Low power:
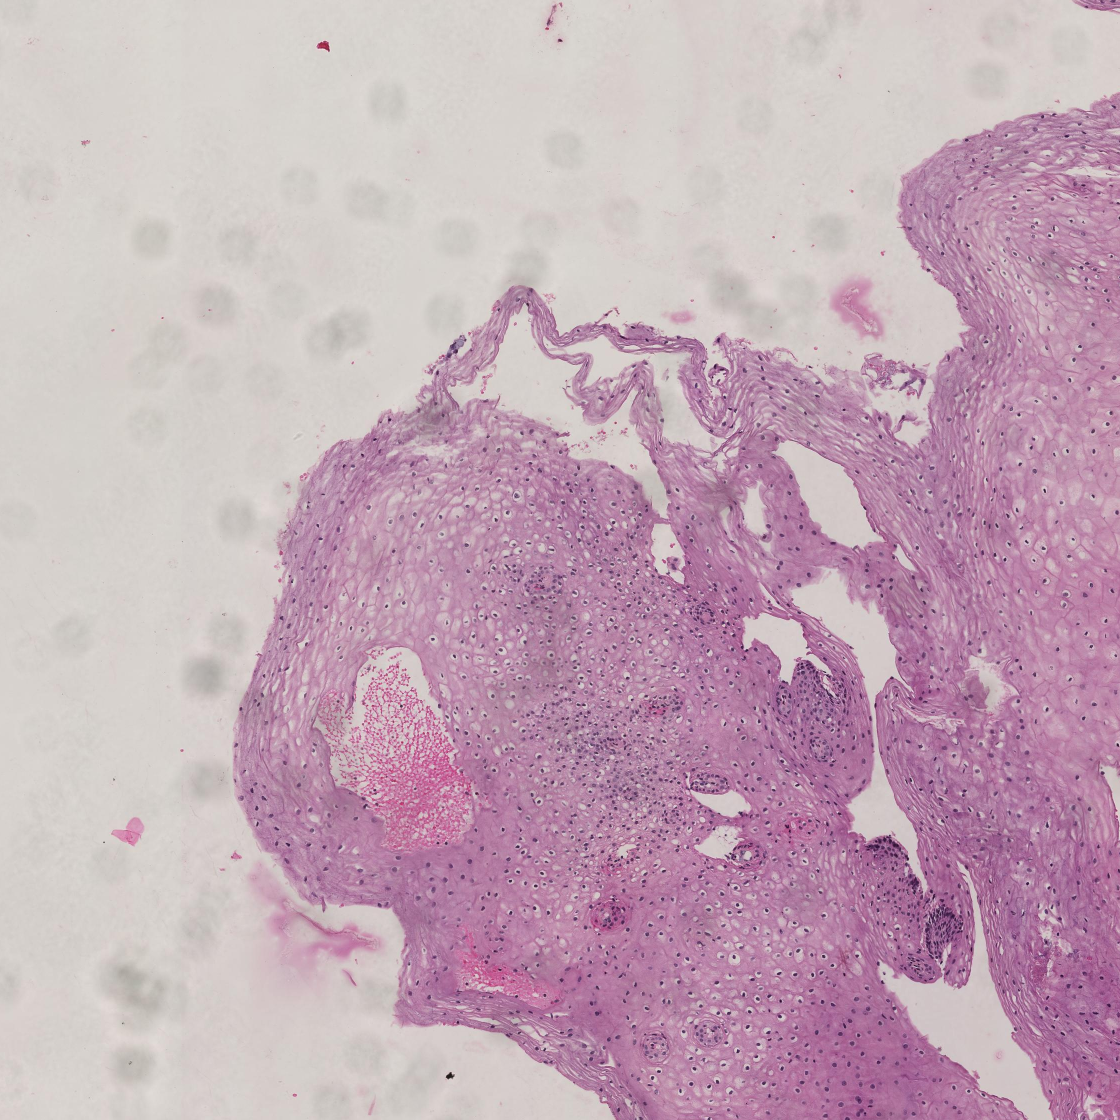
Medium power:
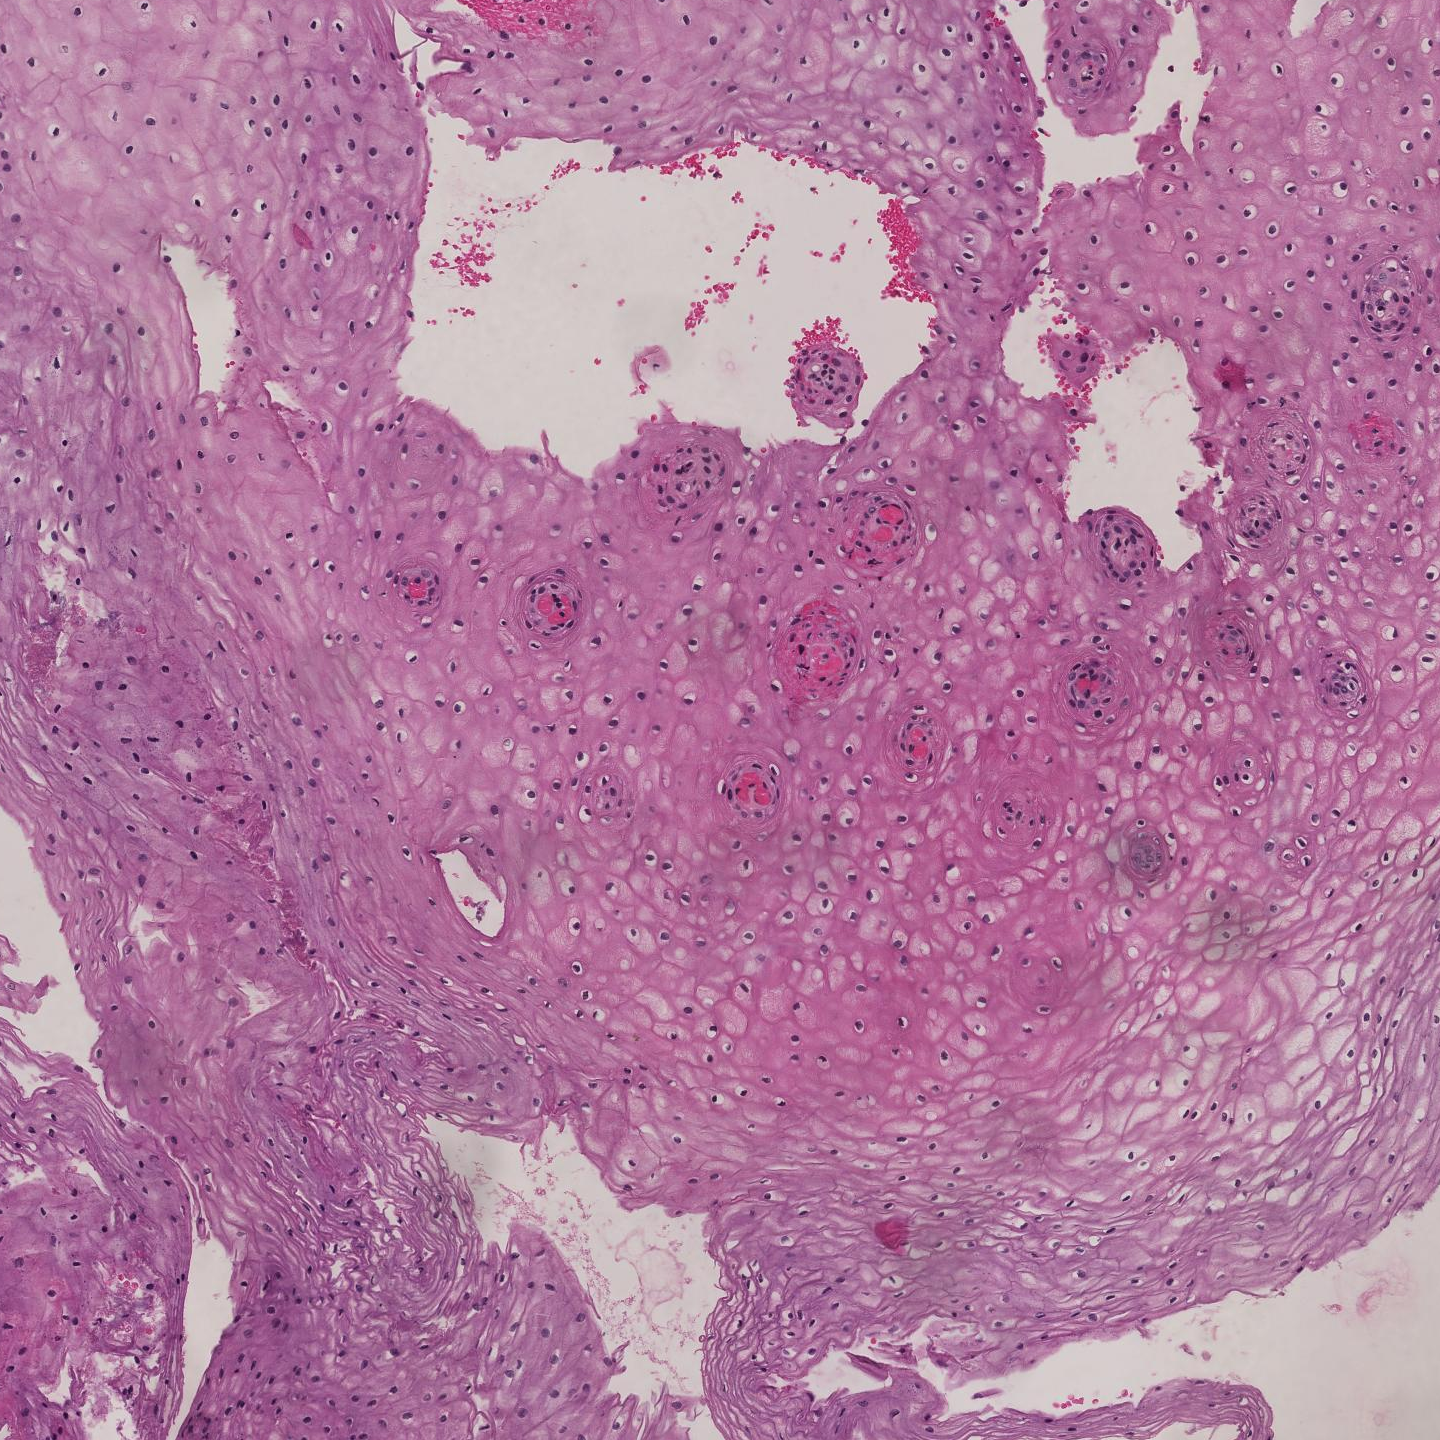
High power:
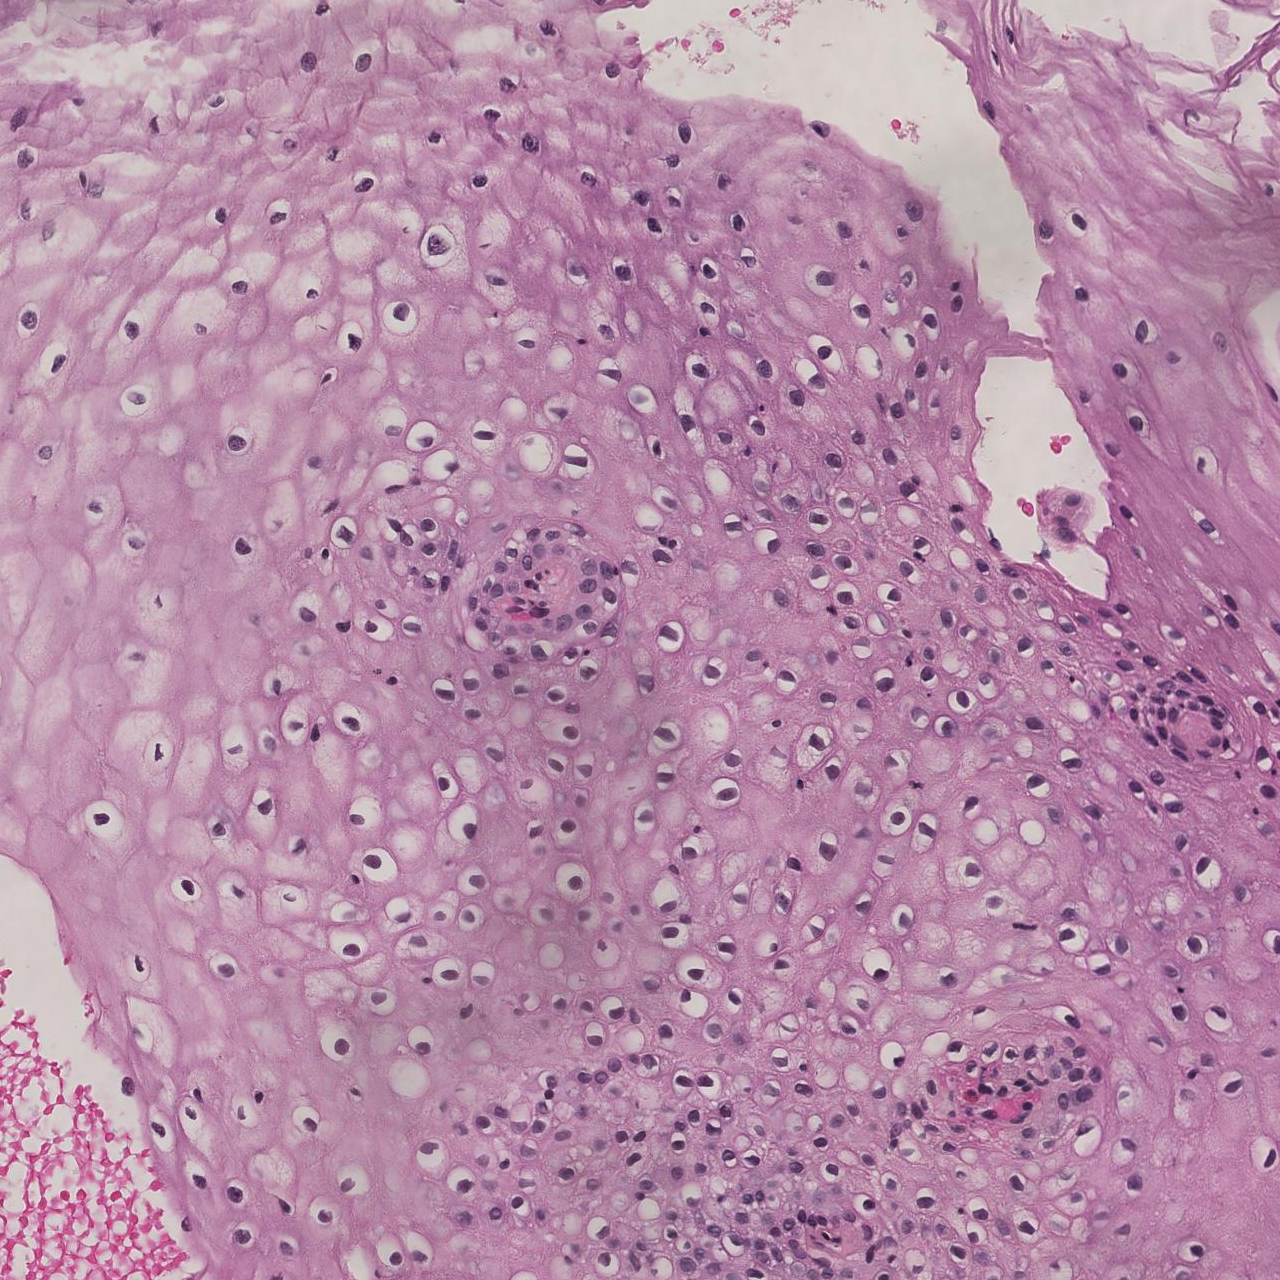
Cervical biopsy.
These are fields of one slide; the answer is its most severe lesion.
Most severe finding on the slide: benign (normal or subnormal).